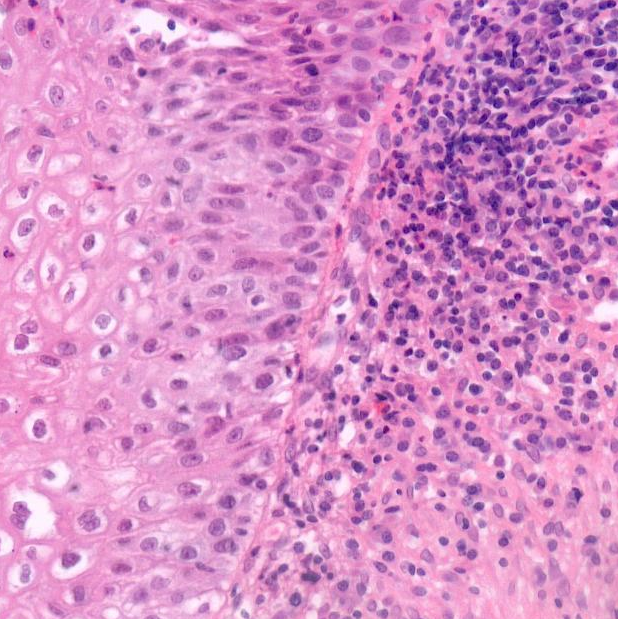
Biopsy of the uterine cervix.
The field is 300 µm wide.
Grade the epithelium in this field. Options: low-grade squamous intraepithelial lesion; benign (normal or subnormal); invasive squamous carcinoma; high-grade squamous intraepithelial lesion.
Low-grade squamous intraepithelial lesion.